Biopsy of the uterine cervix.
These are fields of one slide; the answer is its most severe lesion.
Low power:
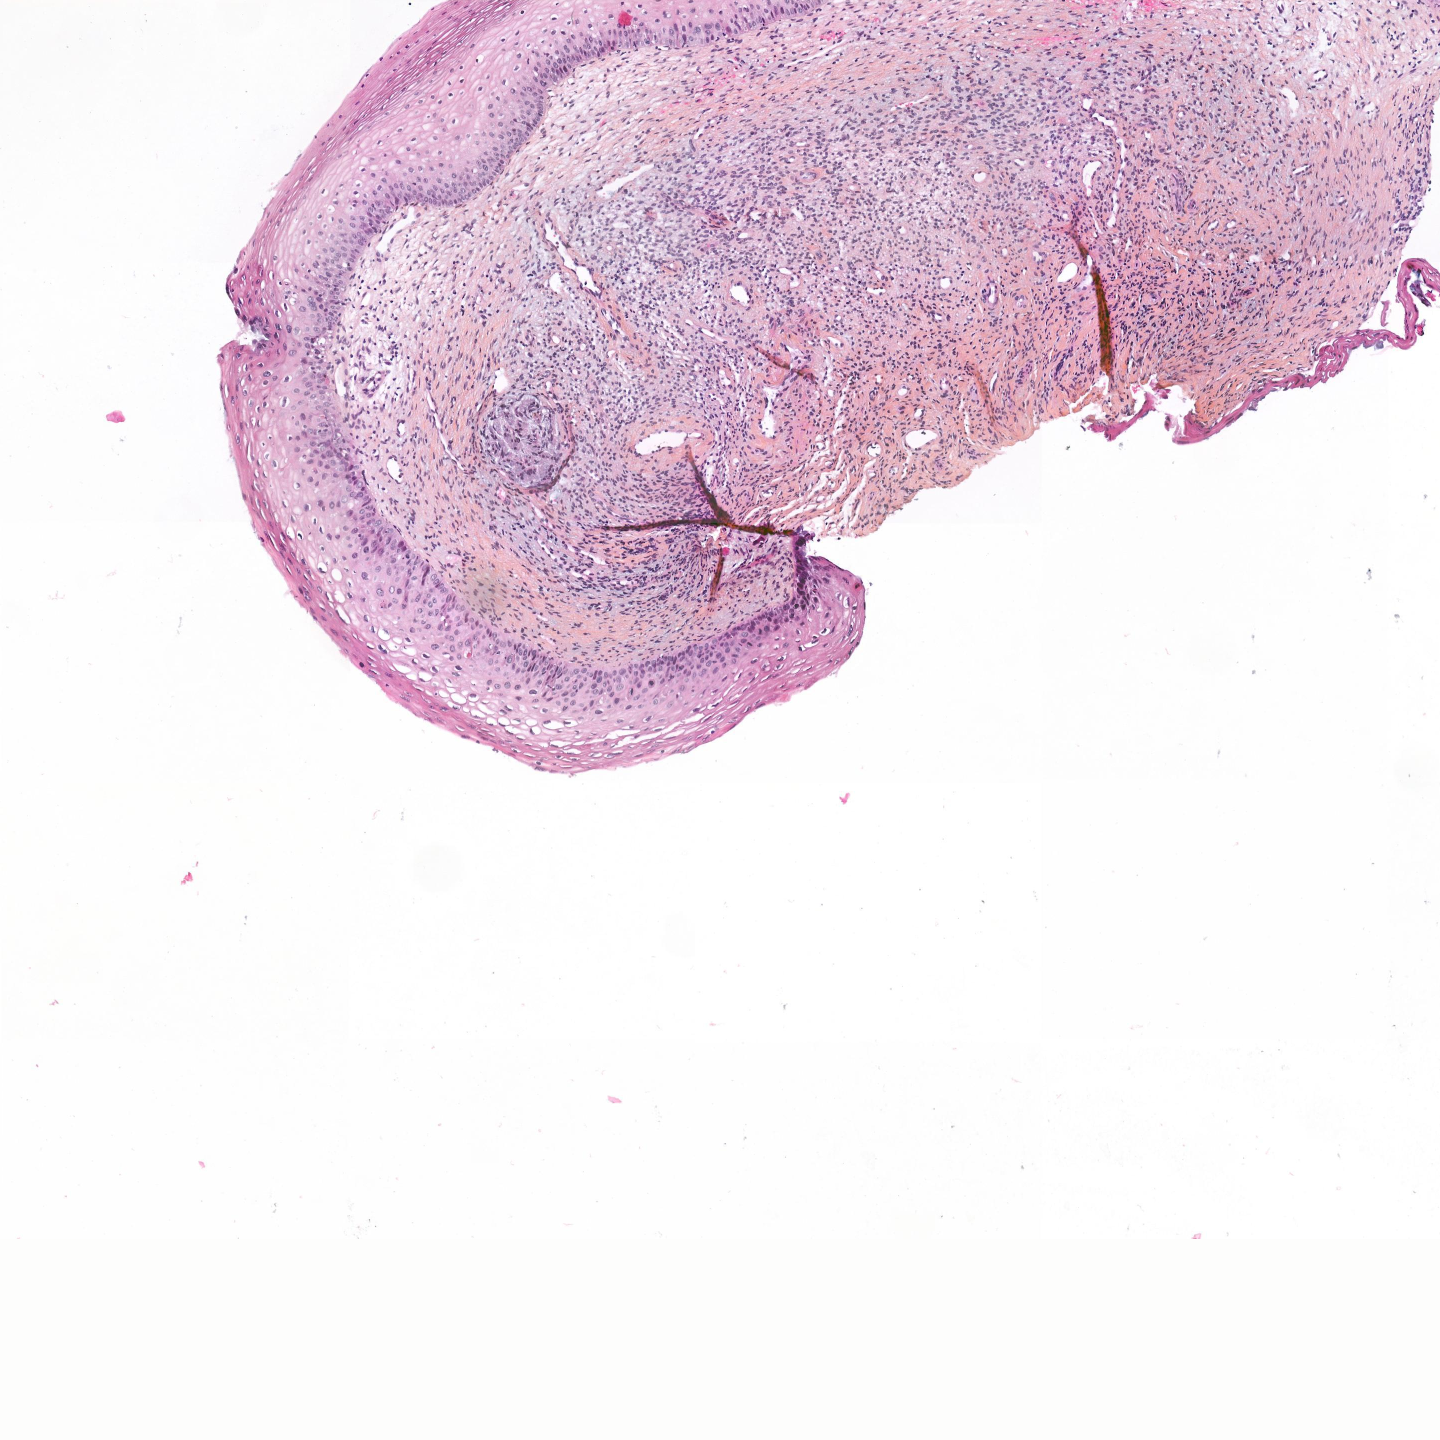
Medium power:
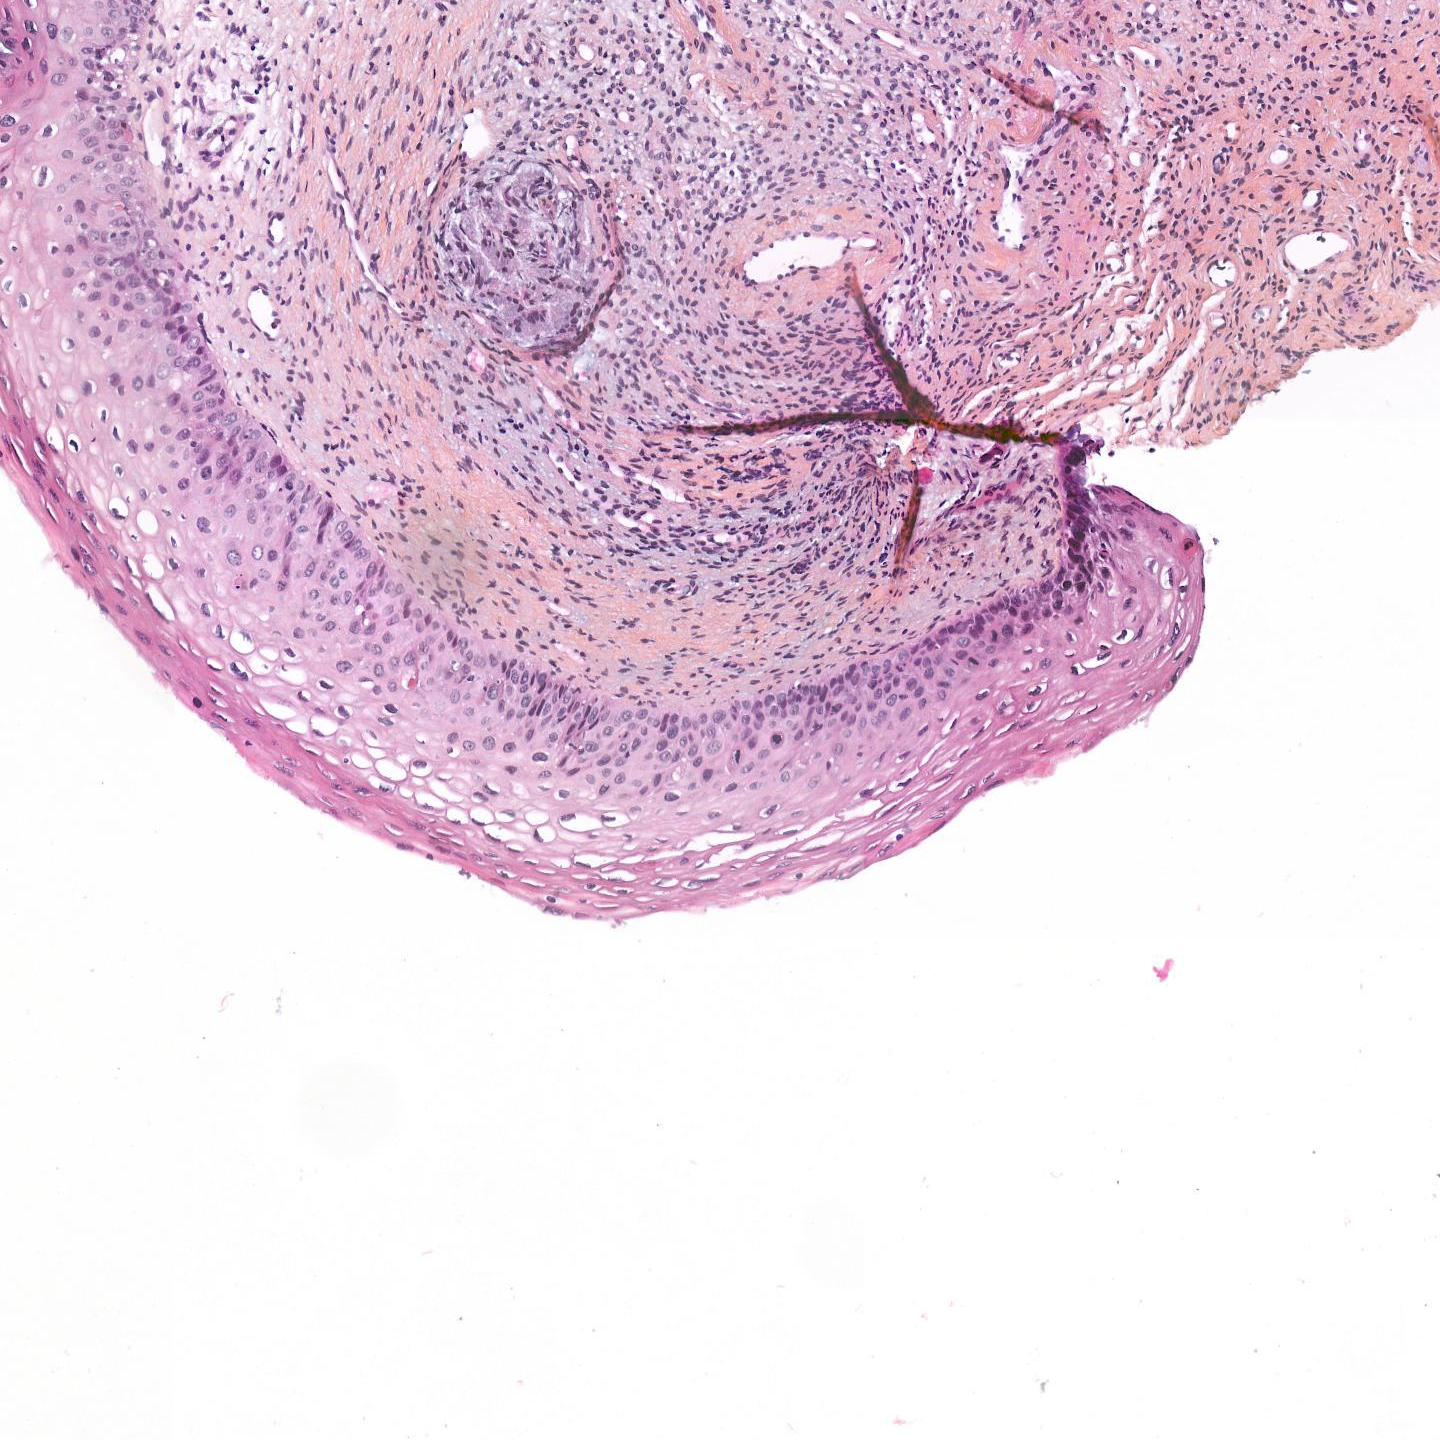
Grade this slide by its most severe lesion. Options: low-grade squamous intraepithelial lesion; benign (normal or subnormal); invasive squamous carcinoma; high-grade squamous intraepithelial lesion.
Low-grade squamous intraepithelial lesion.